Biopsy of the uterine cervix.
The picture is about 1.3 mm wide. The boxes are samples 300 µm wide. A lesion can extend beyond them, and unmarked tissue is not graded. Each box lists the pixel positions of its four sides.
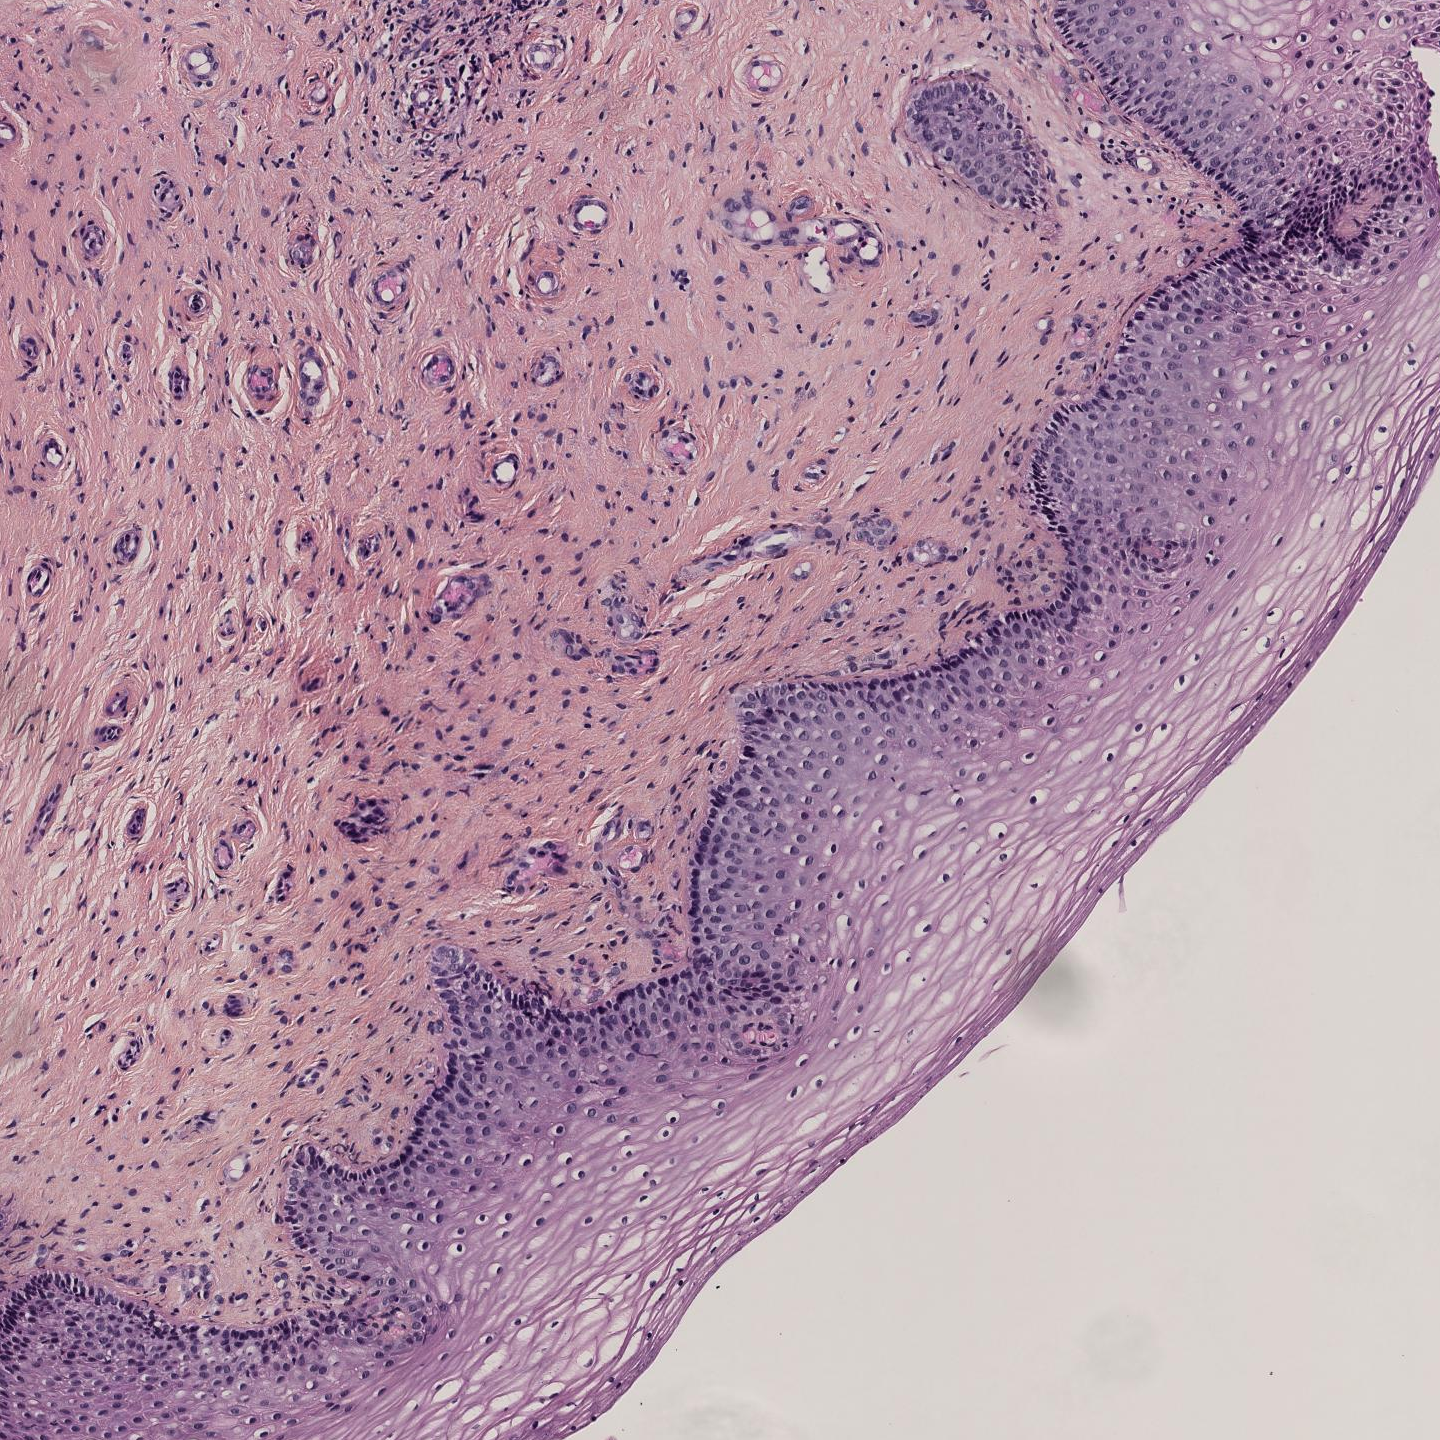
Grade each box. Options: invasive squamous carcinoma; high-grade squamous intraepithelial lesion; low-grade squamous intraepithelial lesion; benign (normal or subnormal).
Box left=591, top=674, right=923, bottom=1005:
Benign (normal or subnormal).
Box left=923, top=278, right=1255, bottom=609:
Benign (normal or subnormal).
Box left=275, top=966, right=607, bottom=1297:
Benign (normal or subnormal).